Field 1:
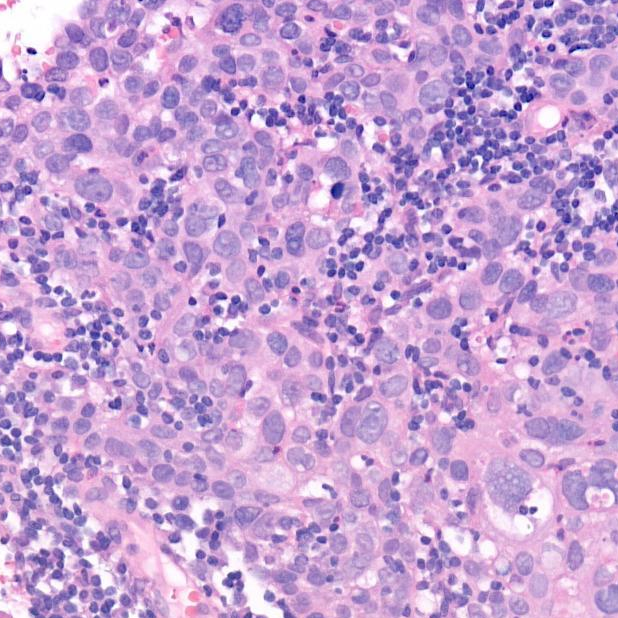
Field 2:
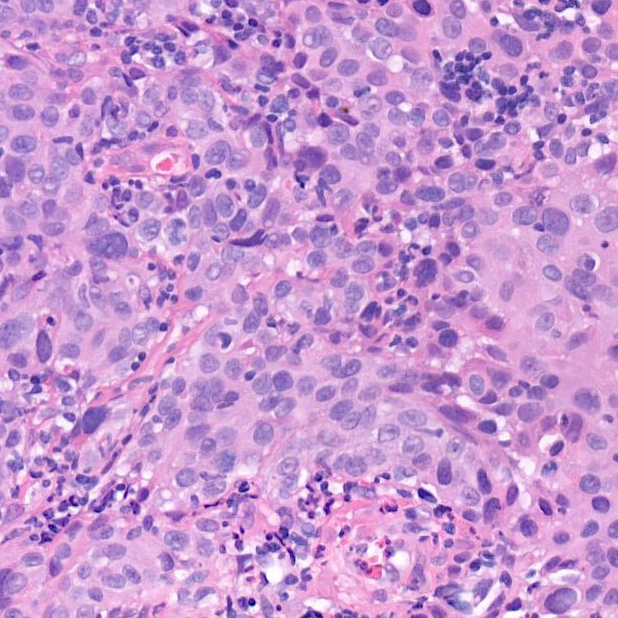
Biopsy of the uterine cervix.
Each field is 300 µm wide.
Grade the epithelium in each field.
Field 1: invasive squamous carcinoma.
Field 2: invasive squamous carcinoma.